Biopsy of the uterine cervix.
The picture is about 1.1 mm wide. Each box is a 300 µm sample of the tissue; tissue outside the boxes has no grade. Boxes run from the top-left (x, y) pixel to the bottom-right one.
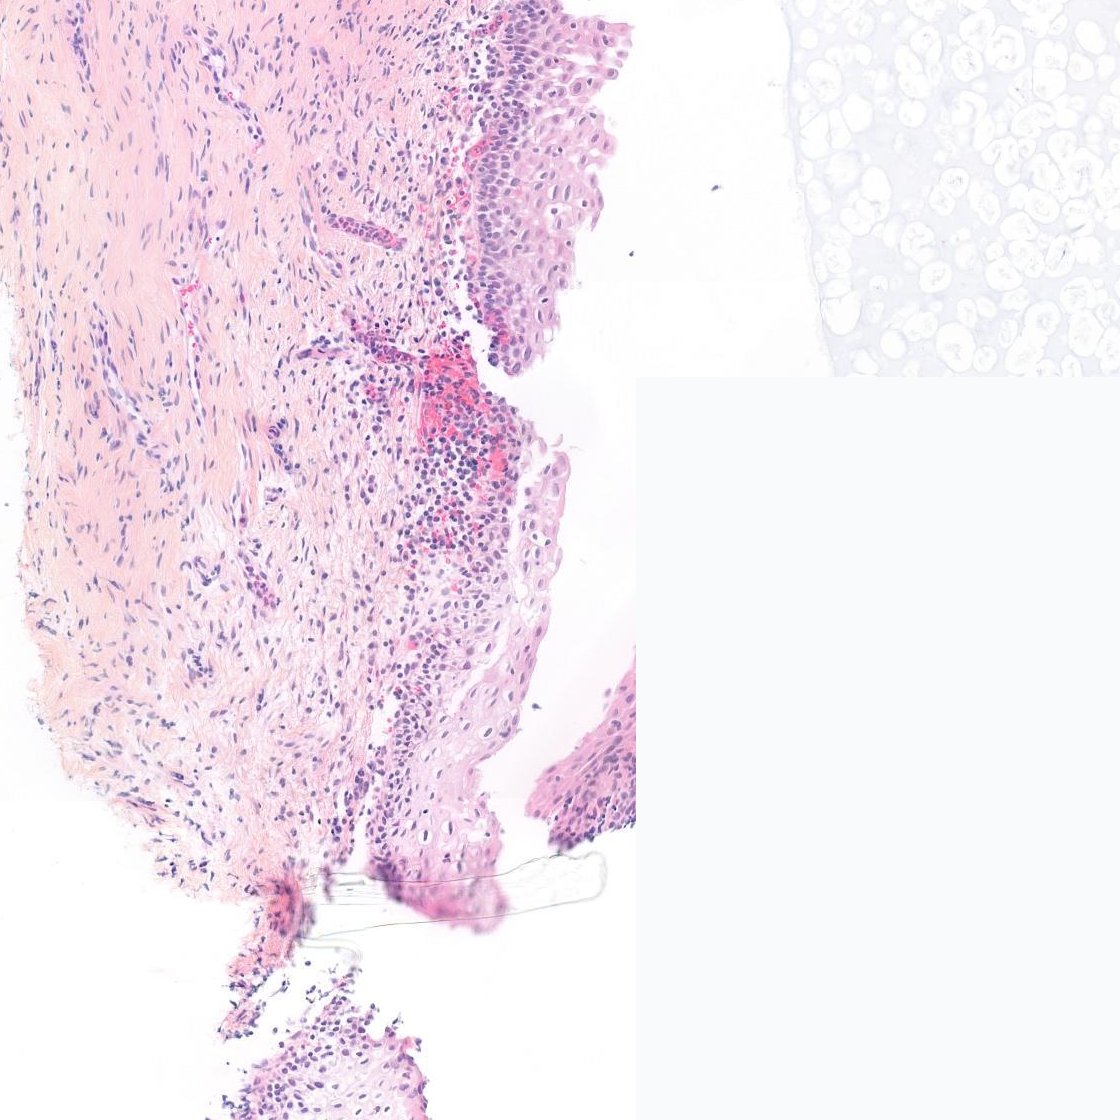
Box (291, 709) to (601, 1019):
LSIL (low-grade squamous intraepithelial lesion).
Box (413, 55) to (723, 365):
LSIL (low-grade squamous intraepithelial lesion).